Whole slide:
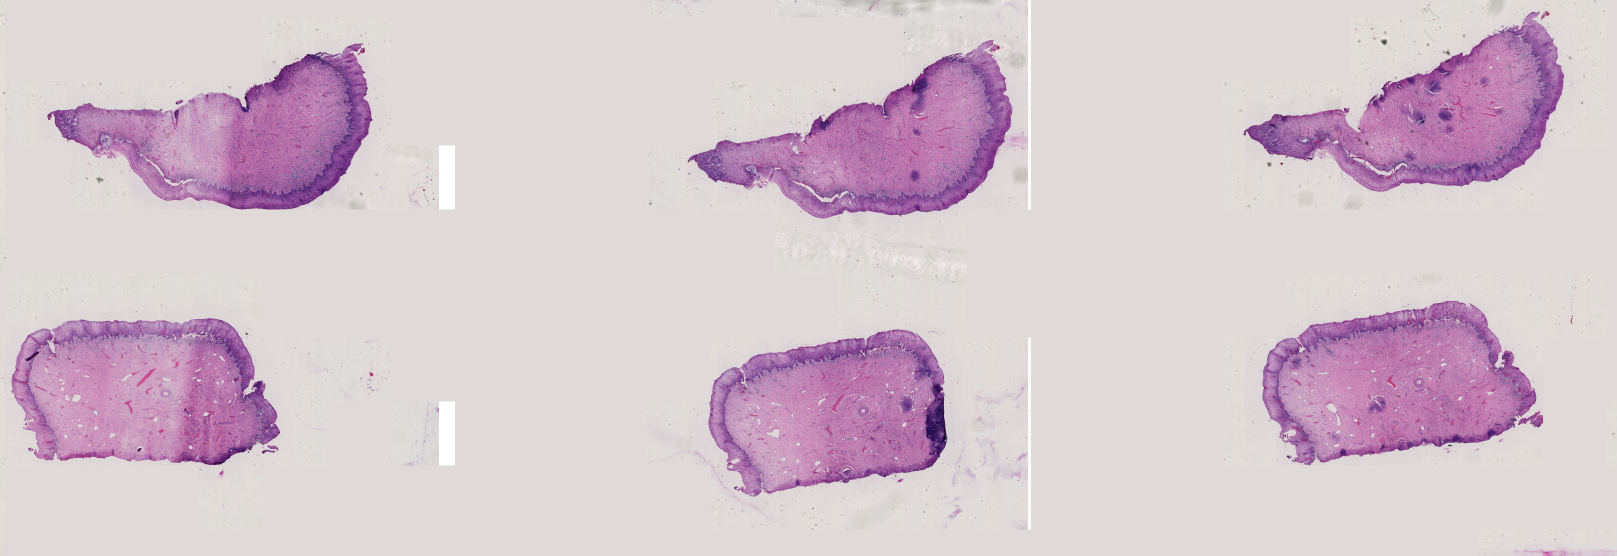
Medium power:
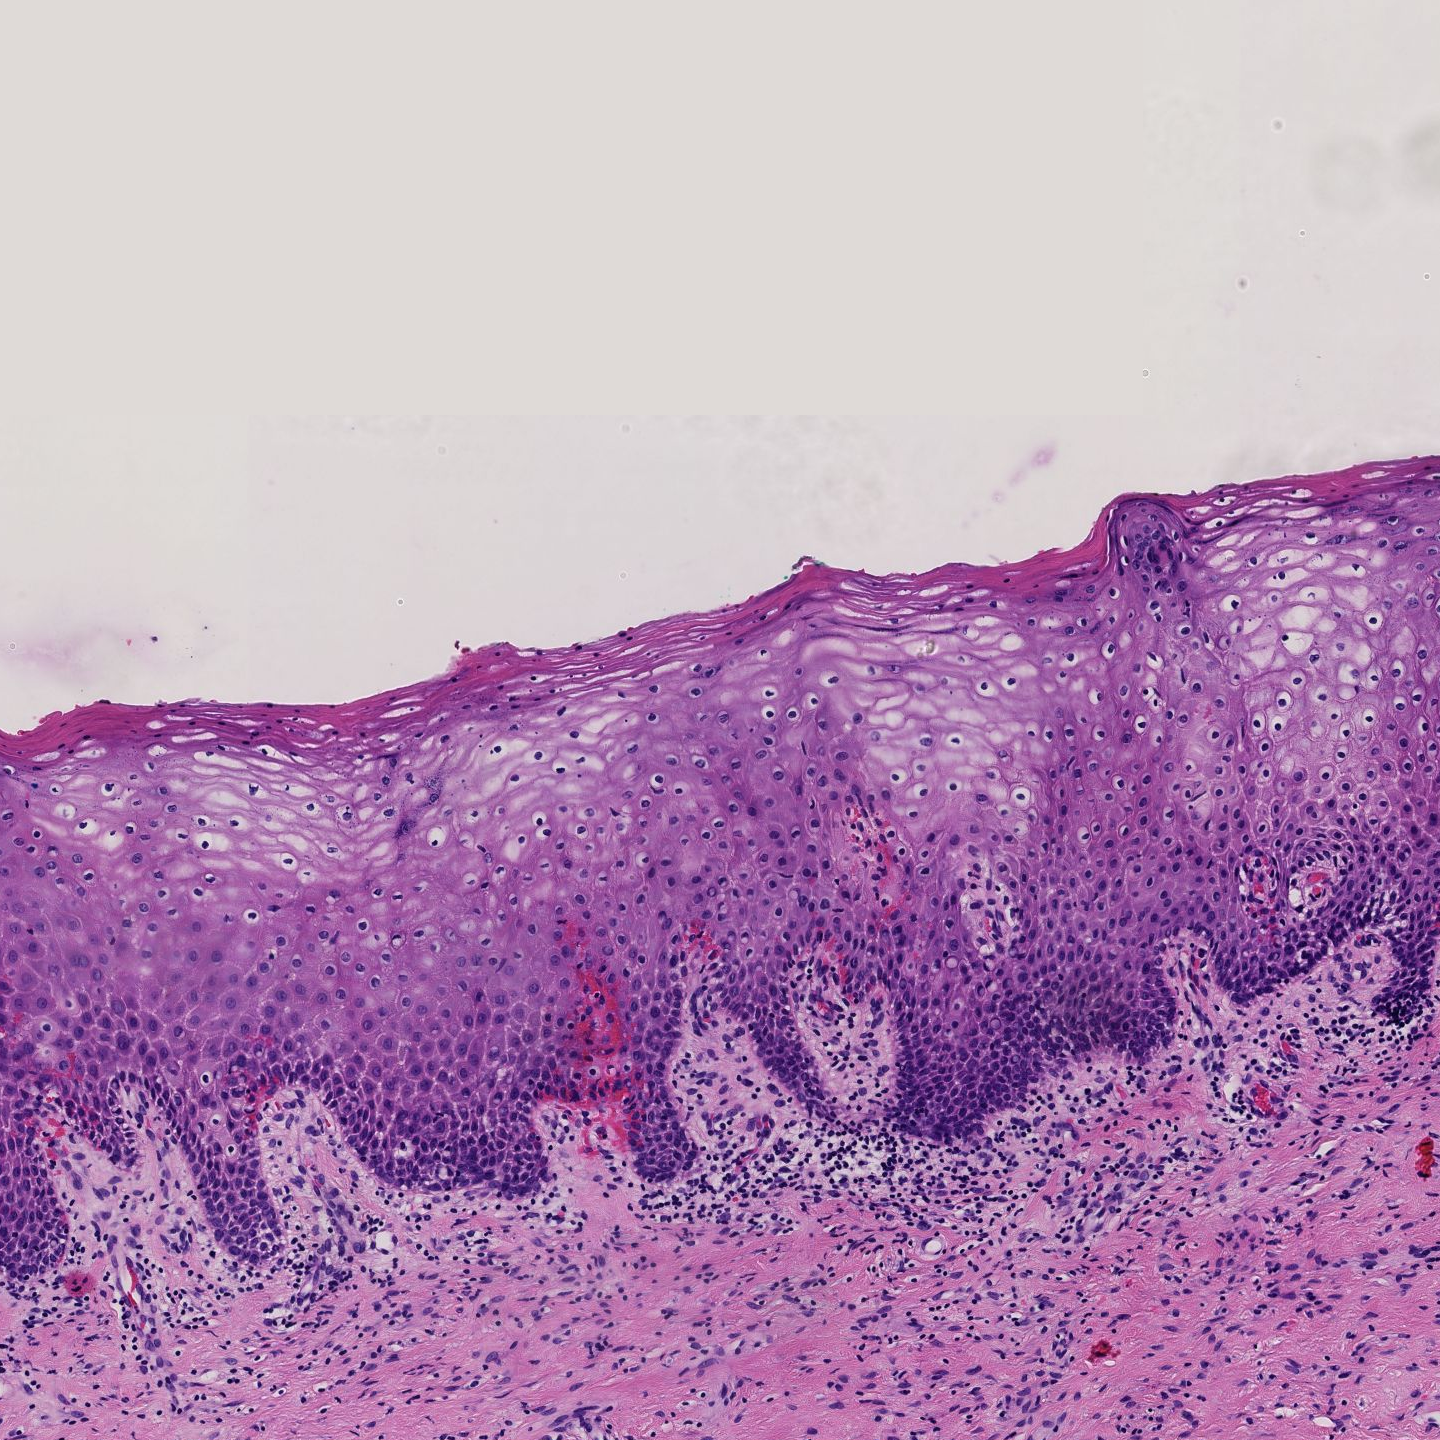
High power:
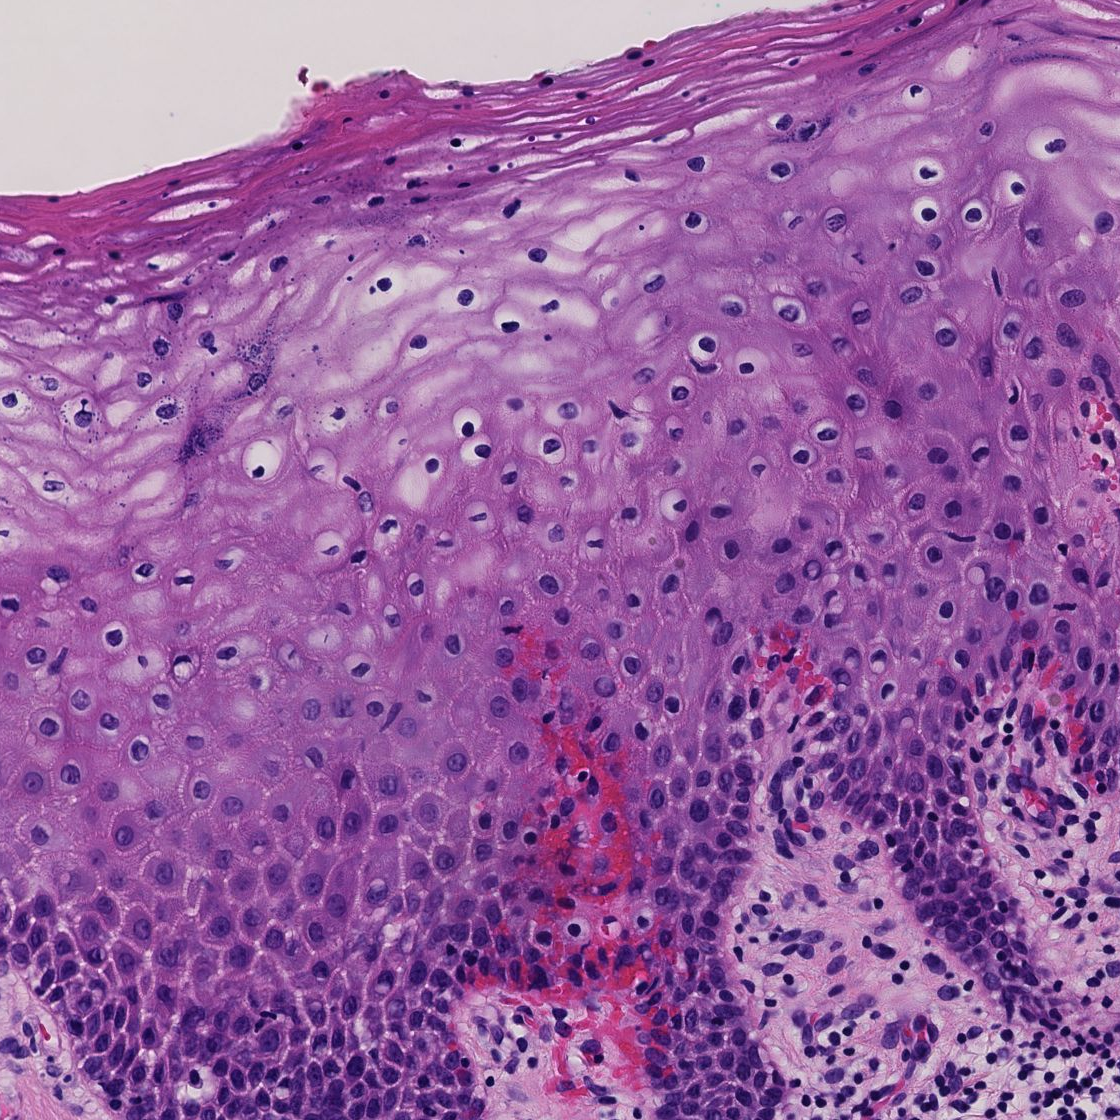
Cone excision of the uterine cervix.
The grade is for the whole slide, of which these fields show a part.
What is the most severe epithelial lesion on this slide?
Benign.